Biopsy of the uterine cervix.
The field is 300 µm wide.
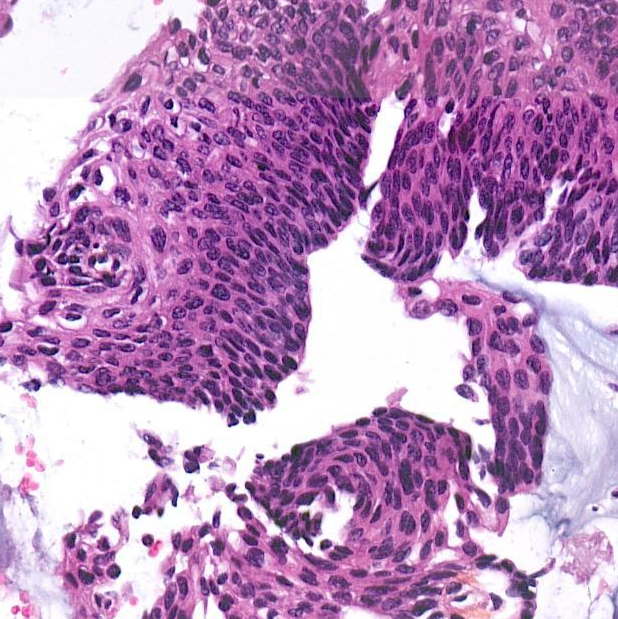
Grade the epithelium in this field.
High-grade squamous intraepithelial lesion.